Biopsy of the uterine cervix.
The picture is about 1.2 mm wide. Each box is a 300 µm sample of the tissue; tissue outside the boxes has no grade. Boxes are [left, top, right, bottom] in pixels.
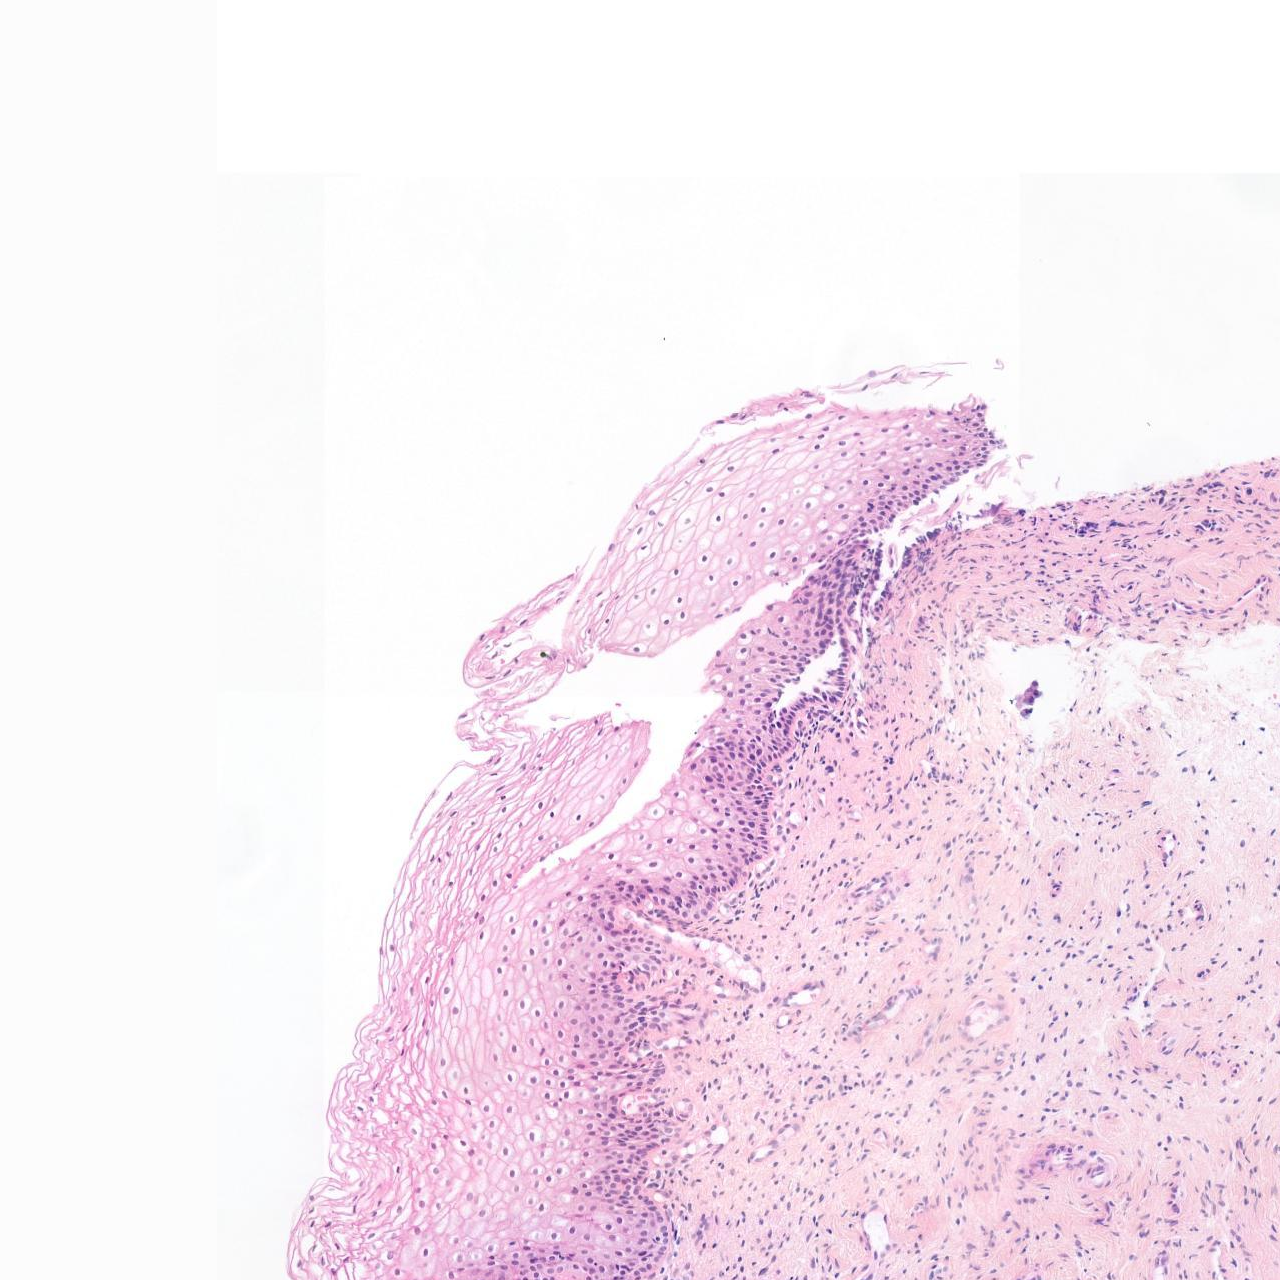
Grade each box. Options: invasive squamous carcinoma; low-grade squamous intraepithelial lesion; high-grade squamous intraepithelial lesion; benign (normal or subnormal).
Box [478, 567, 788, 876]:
Benign (normal or subnormal).